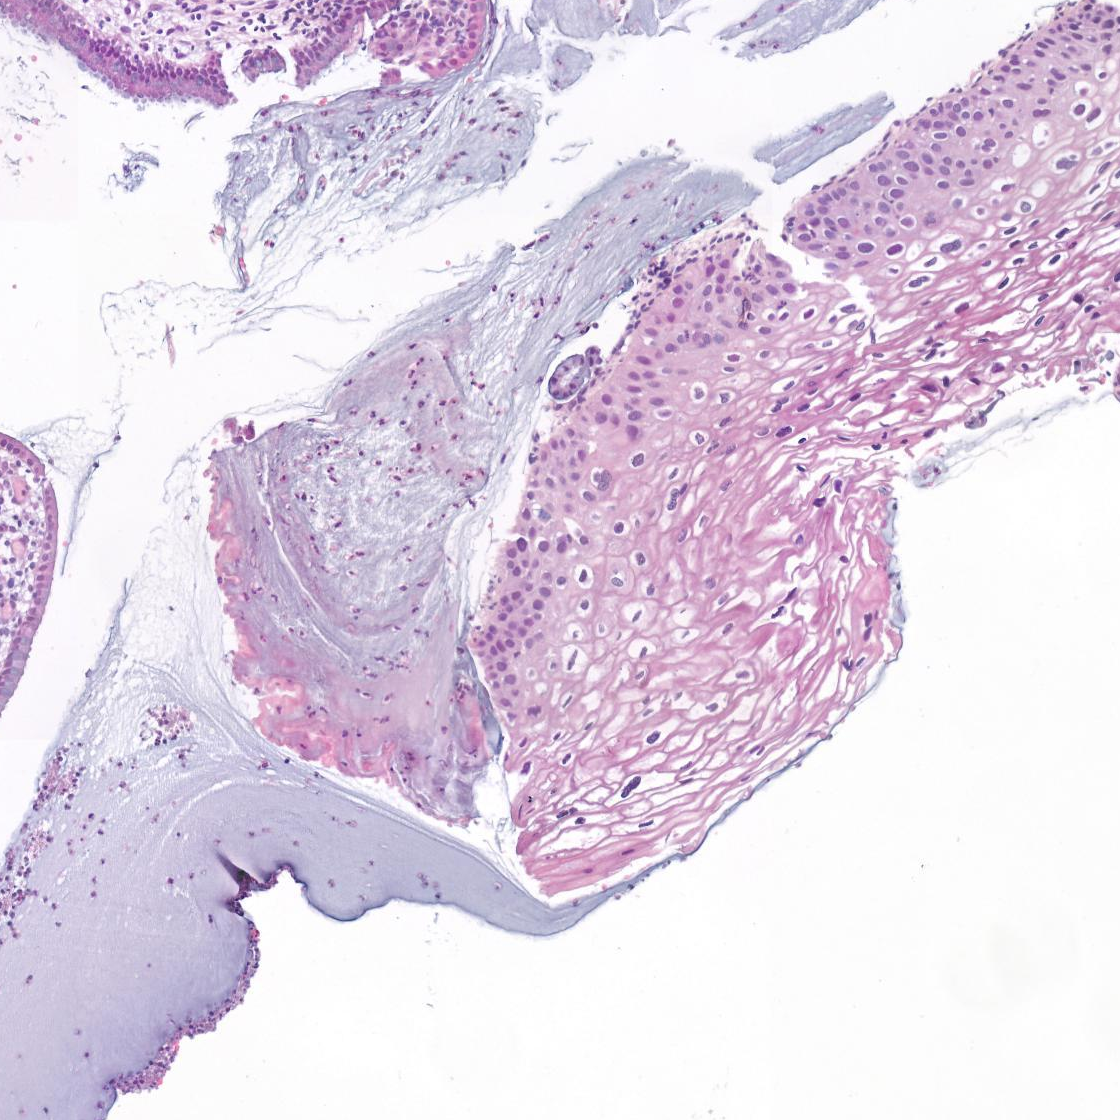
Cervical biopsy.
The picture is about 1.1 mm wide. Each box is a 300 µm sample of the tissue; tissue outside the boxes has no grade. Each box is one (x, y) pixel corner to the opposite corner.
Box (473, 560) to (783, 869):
LSIL (low-grade squamous intraepithelial lesion).
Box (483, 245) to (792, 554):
LSIL (low-grade squamous intraepithelial lesion).
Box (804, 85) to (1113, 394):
LSIL (low-grade squamous intraepithelial lesion).